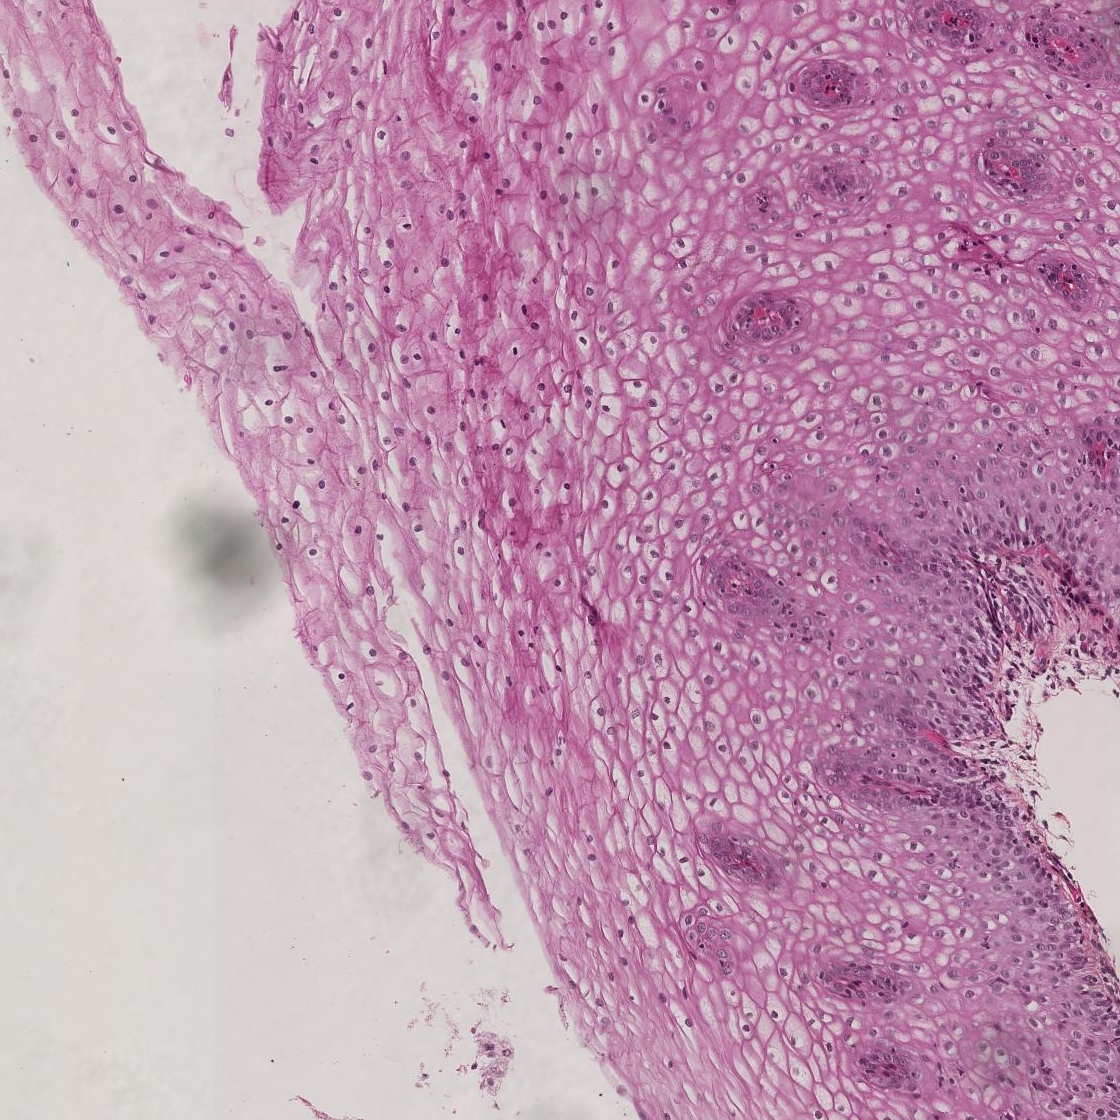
Cervical biopsy.
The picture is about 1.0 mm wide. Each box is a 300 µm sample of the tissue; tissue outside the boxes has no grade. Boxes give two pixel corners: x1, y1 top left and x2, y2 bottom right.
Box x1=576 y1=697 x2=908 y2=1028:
Benign.